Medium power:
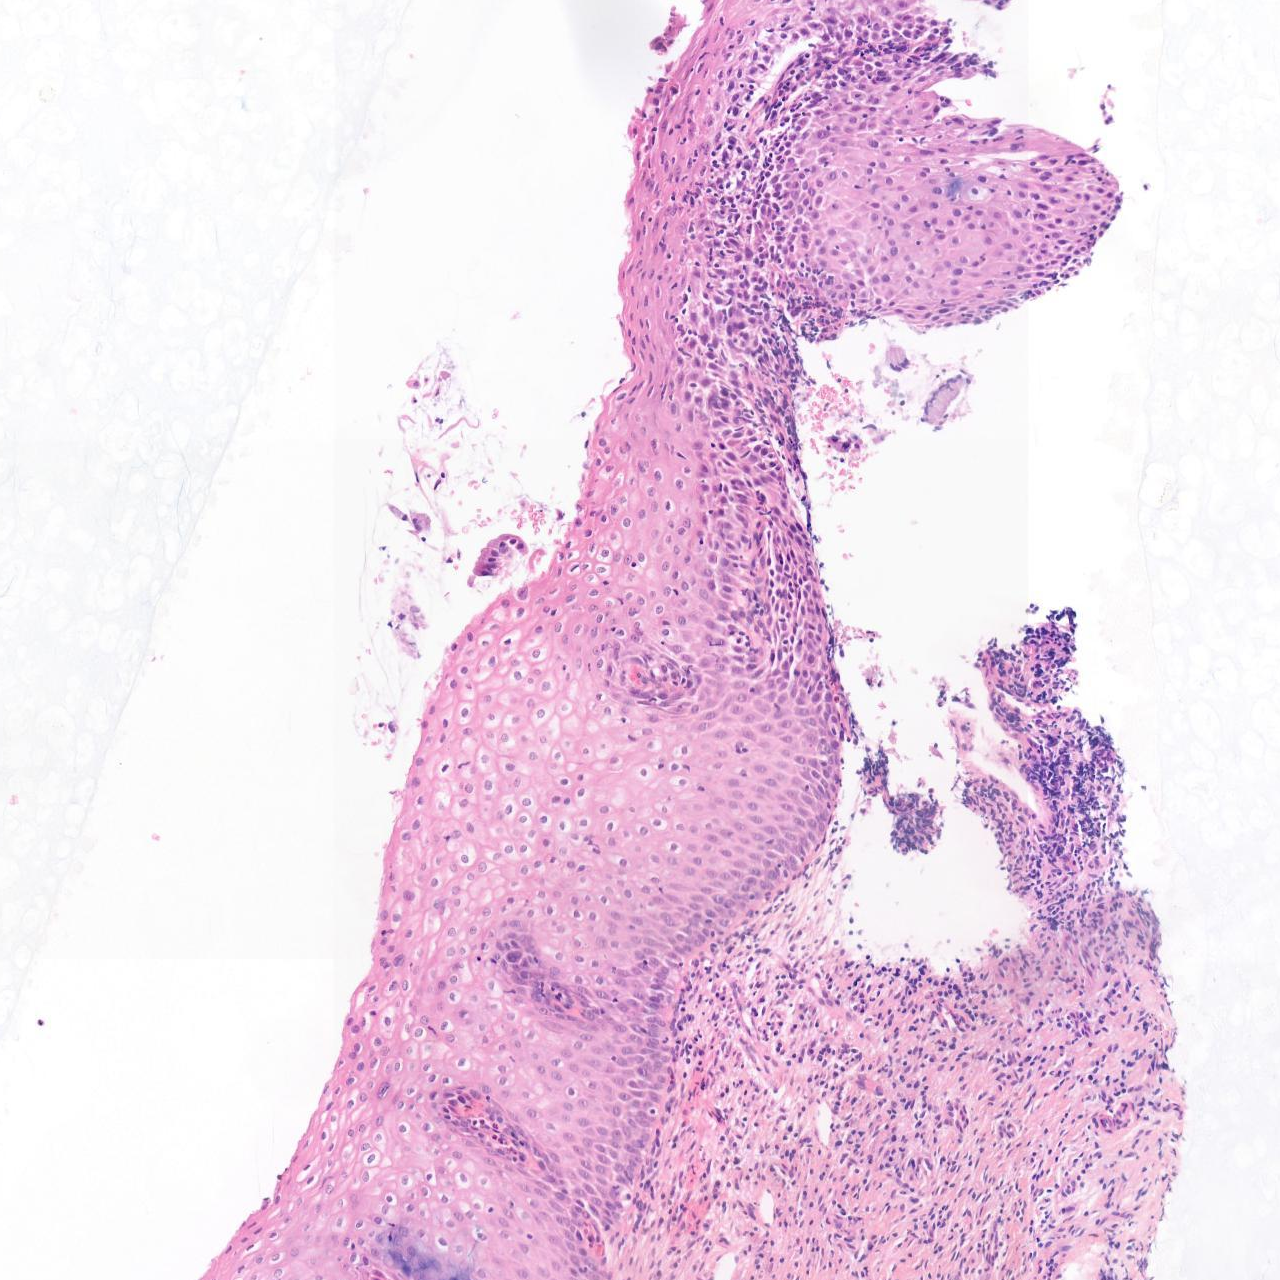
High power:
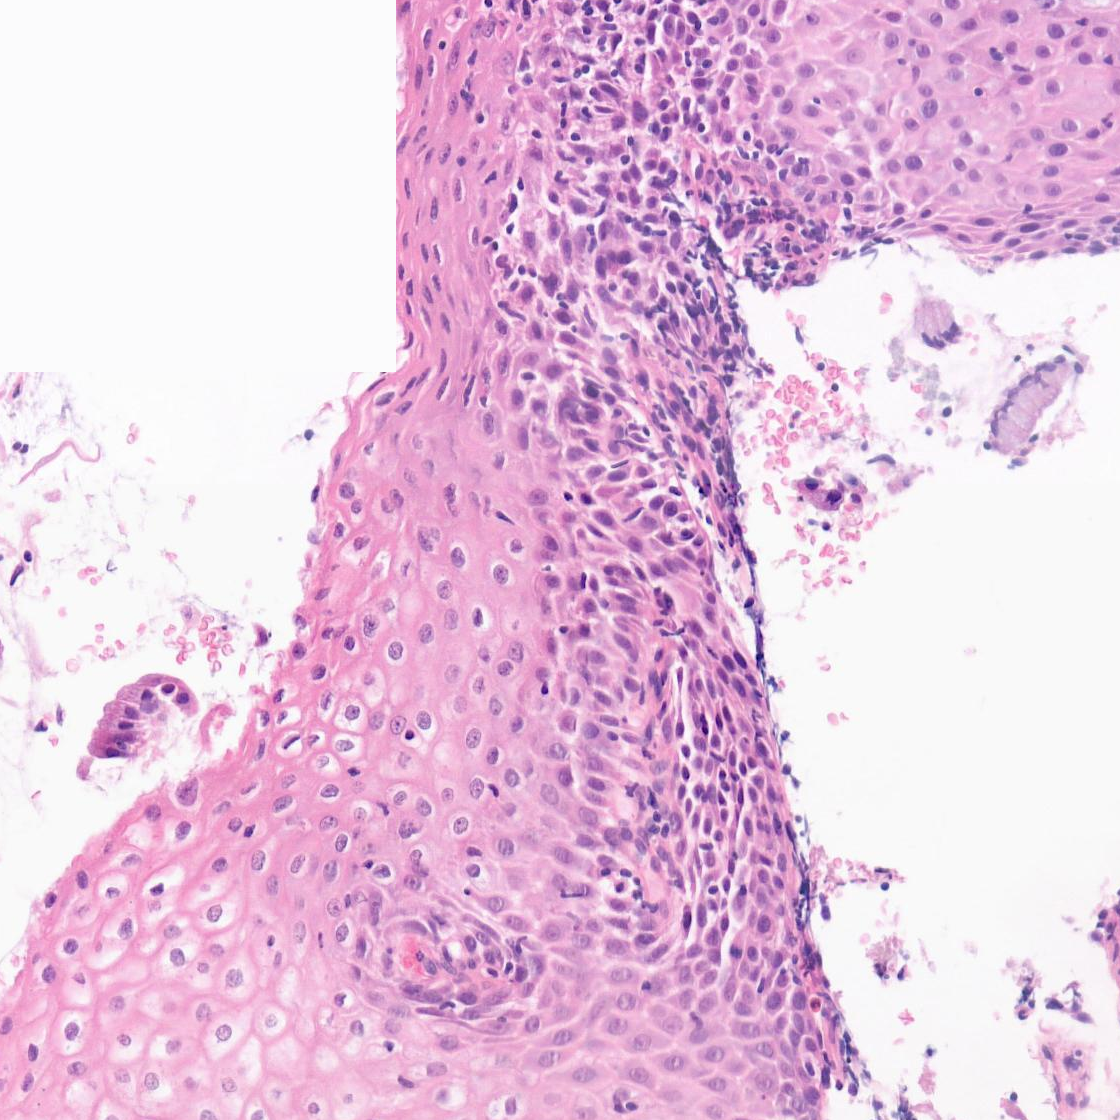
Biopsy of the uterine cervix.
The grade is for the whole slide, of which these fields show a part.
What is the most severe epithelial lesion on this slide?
Benign (normal or subnormal).